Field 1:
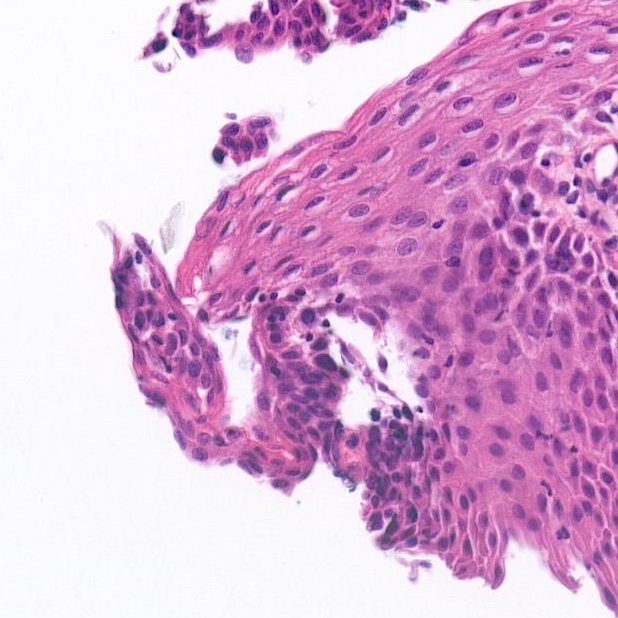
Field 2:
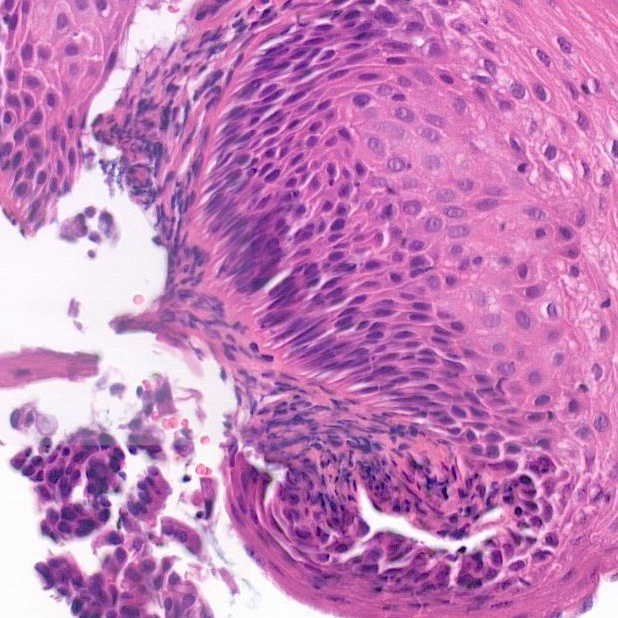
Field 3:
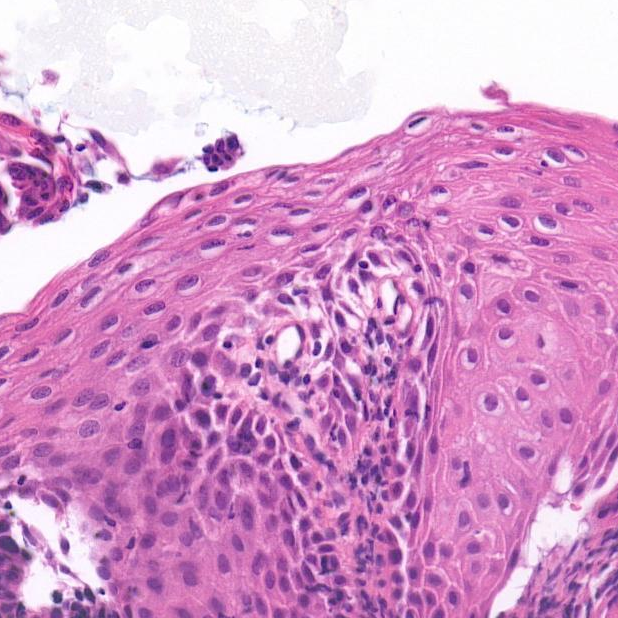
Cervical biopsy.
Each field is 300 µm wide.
Field 1: benign (normal or subnormal).
Field 2: benign (normal or subnormal).
Field 3: benign (normal or subnormal).